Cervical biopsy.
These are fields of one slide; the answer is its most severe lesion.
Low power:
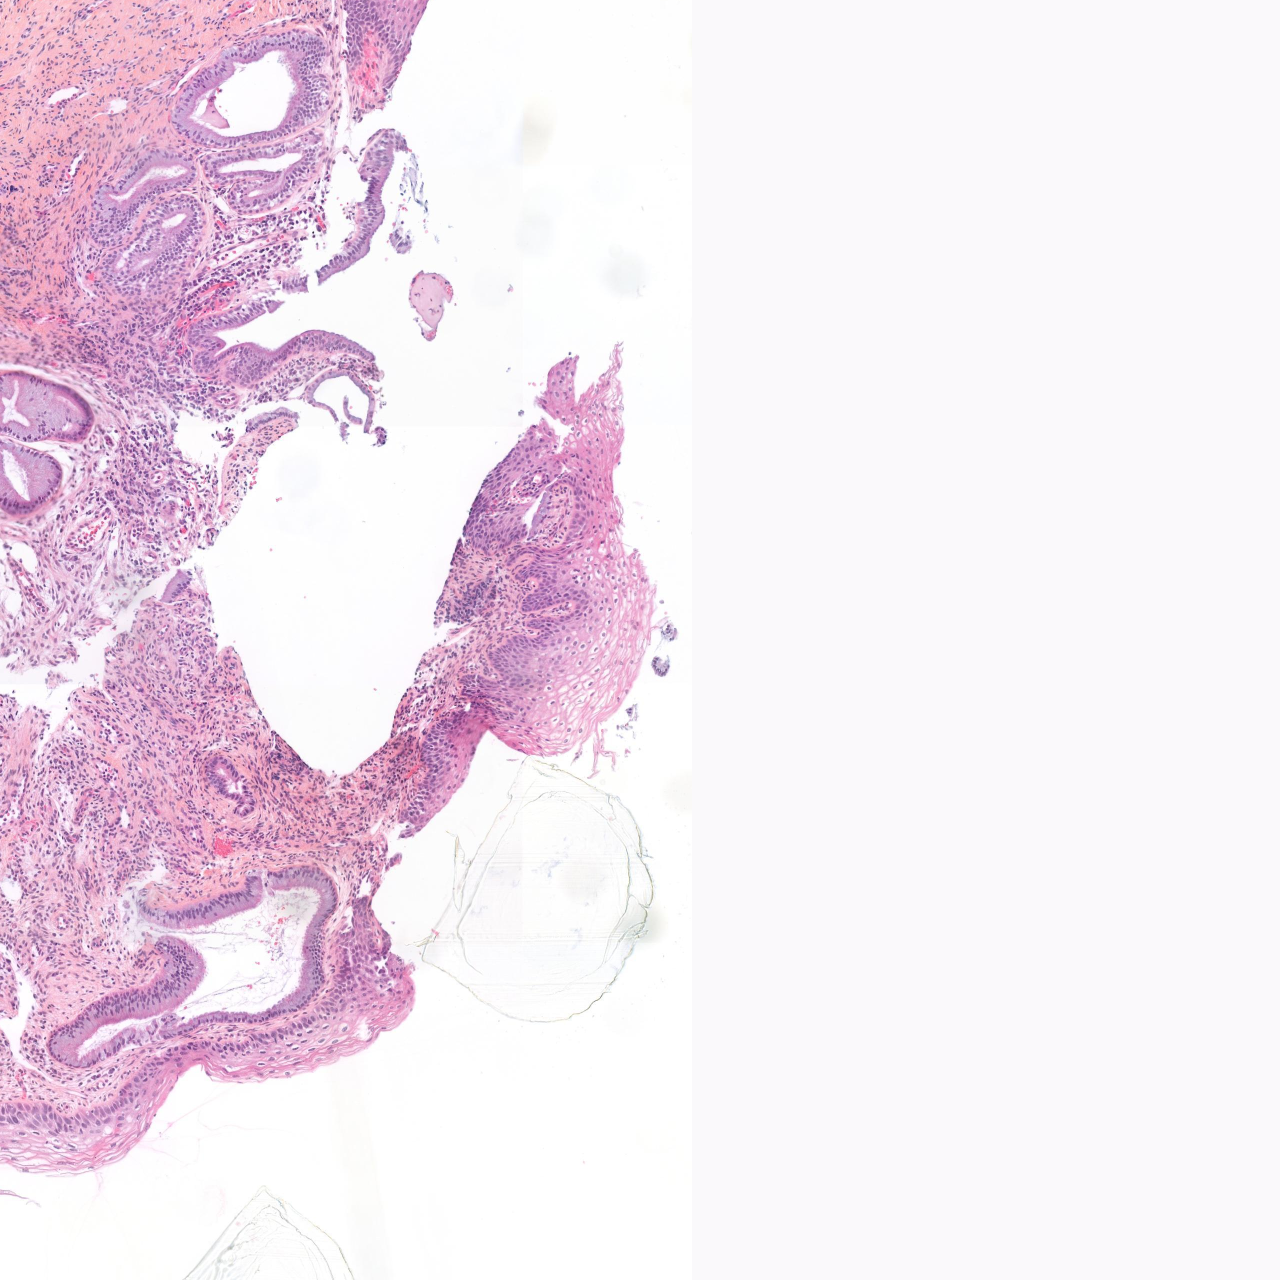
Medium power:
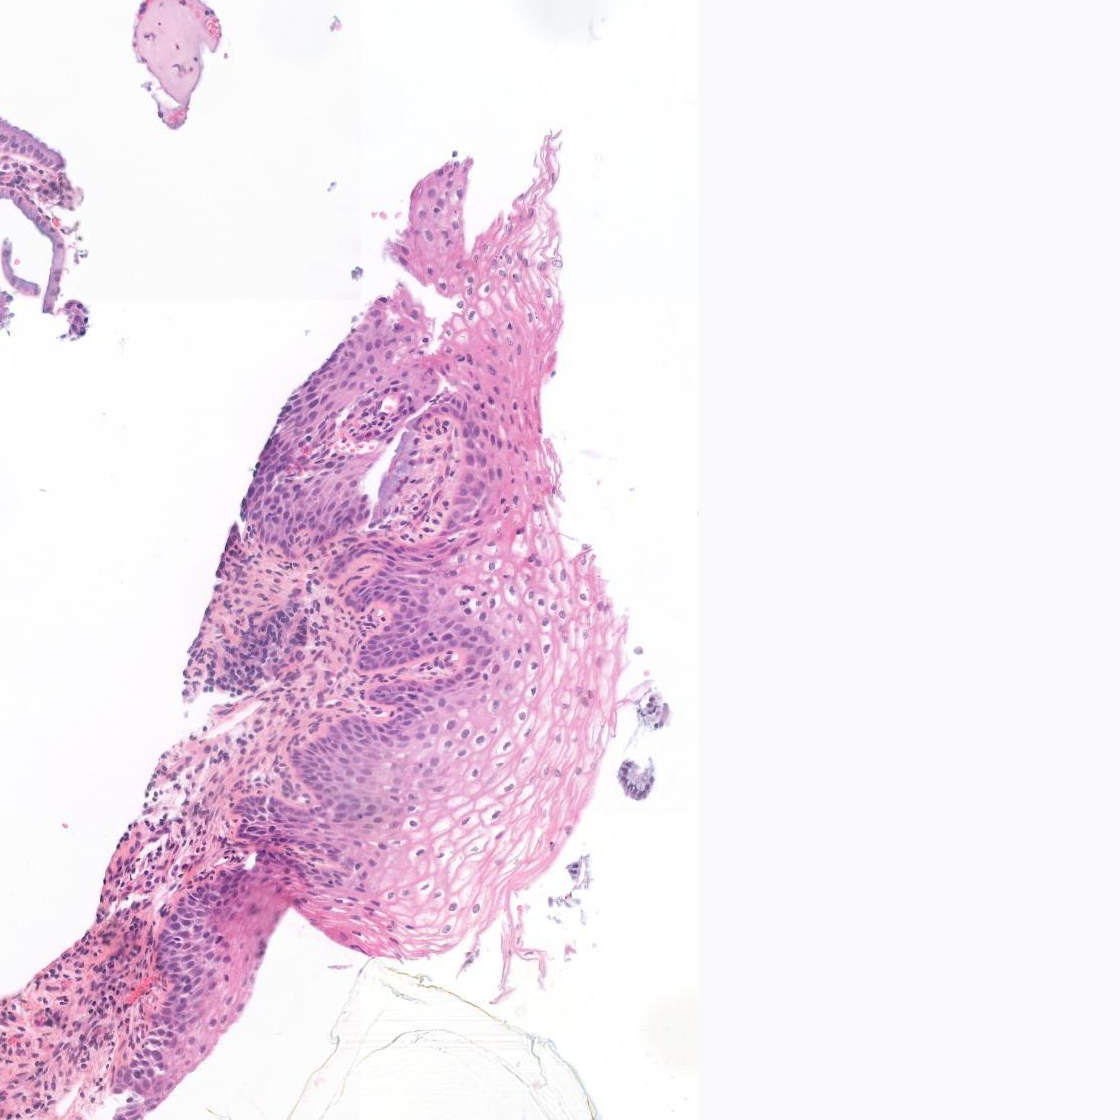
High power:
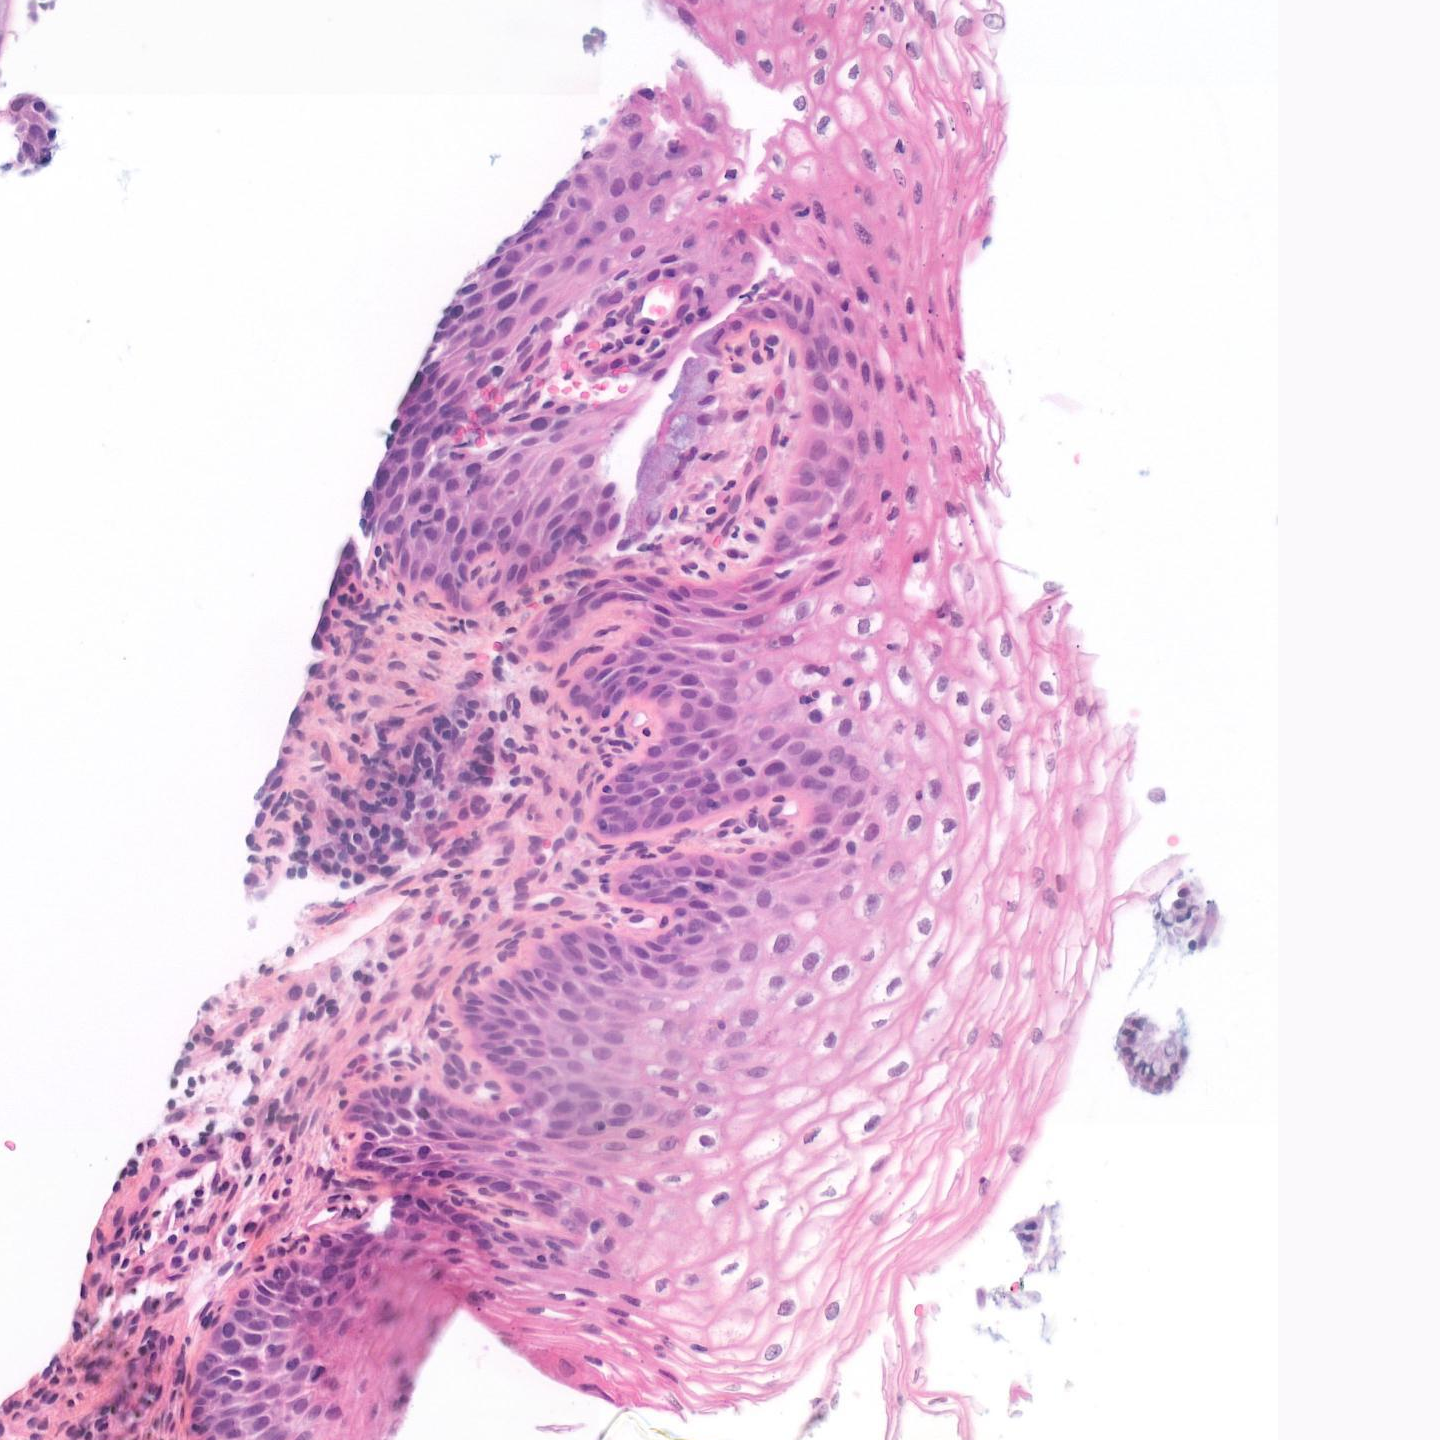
Slide grade: LSIL (low-grade squamous intraepithelial lesion).